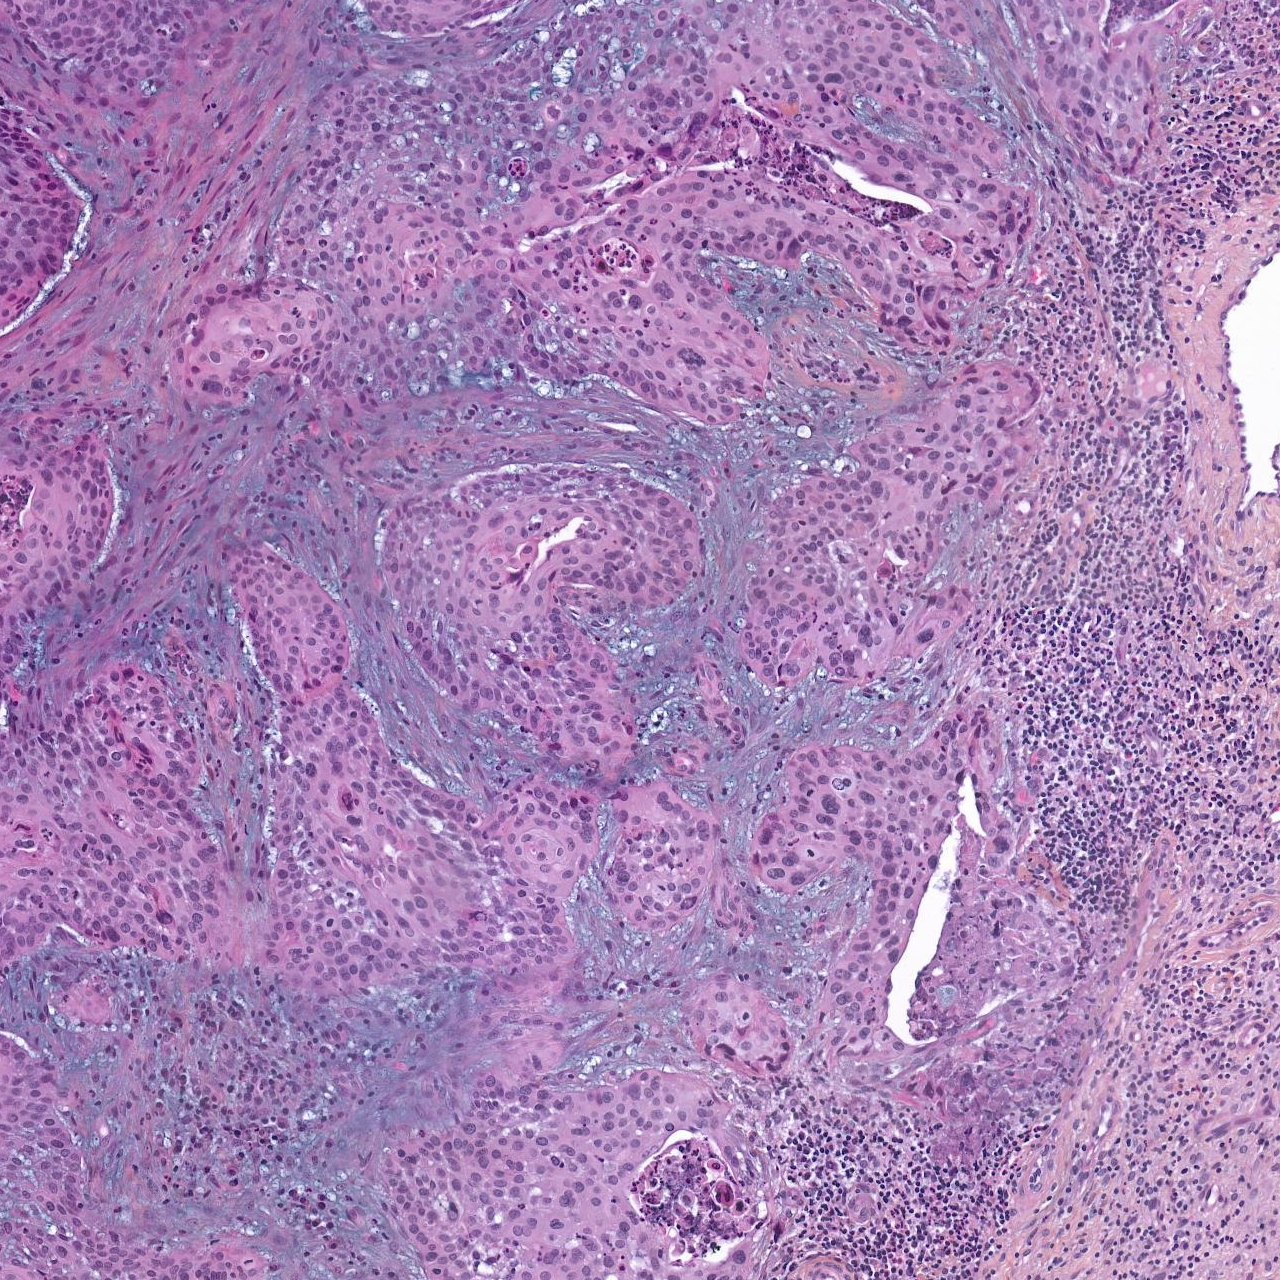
Biopsy of the uterine cervix.
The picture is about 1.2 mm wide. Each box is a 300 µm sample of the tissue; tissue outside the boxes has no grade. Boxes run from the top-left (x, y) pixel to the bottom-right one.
Invasive cancer (squamous carcinoma): (722, 82) to (1031, 391); (537, 820) to (846, 1130)